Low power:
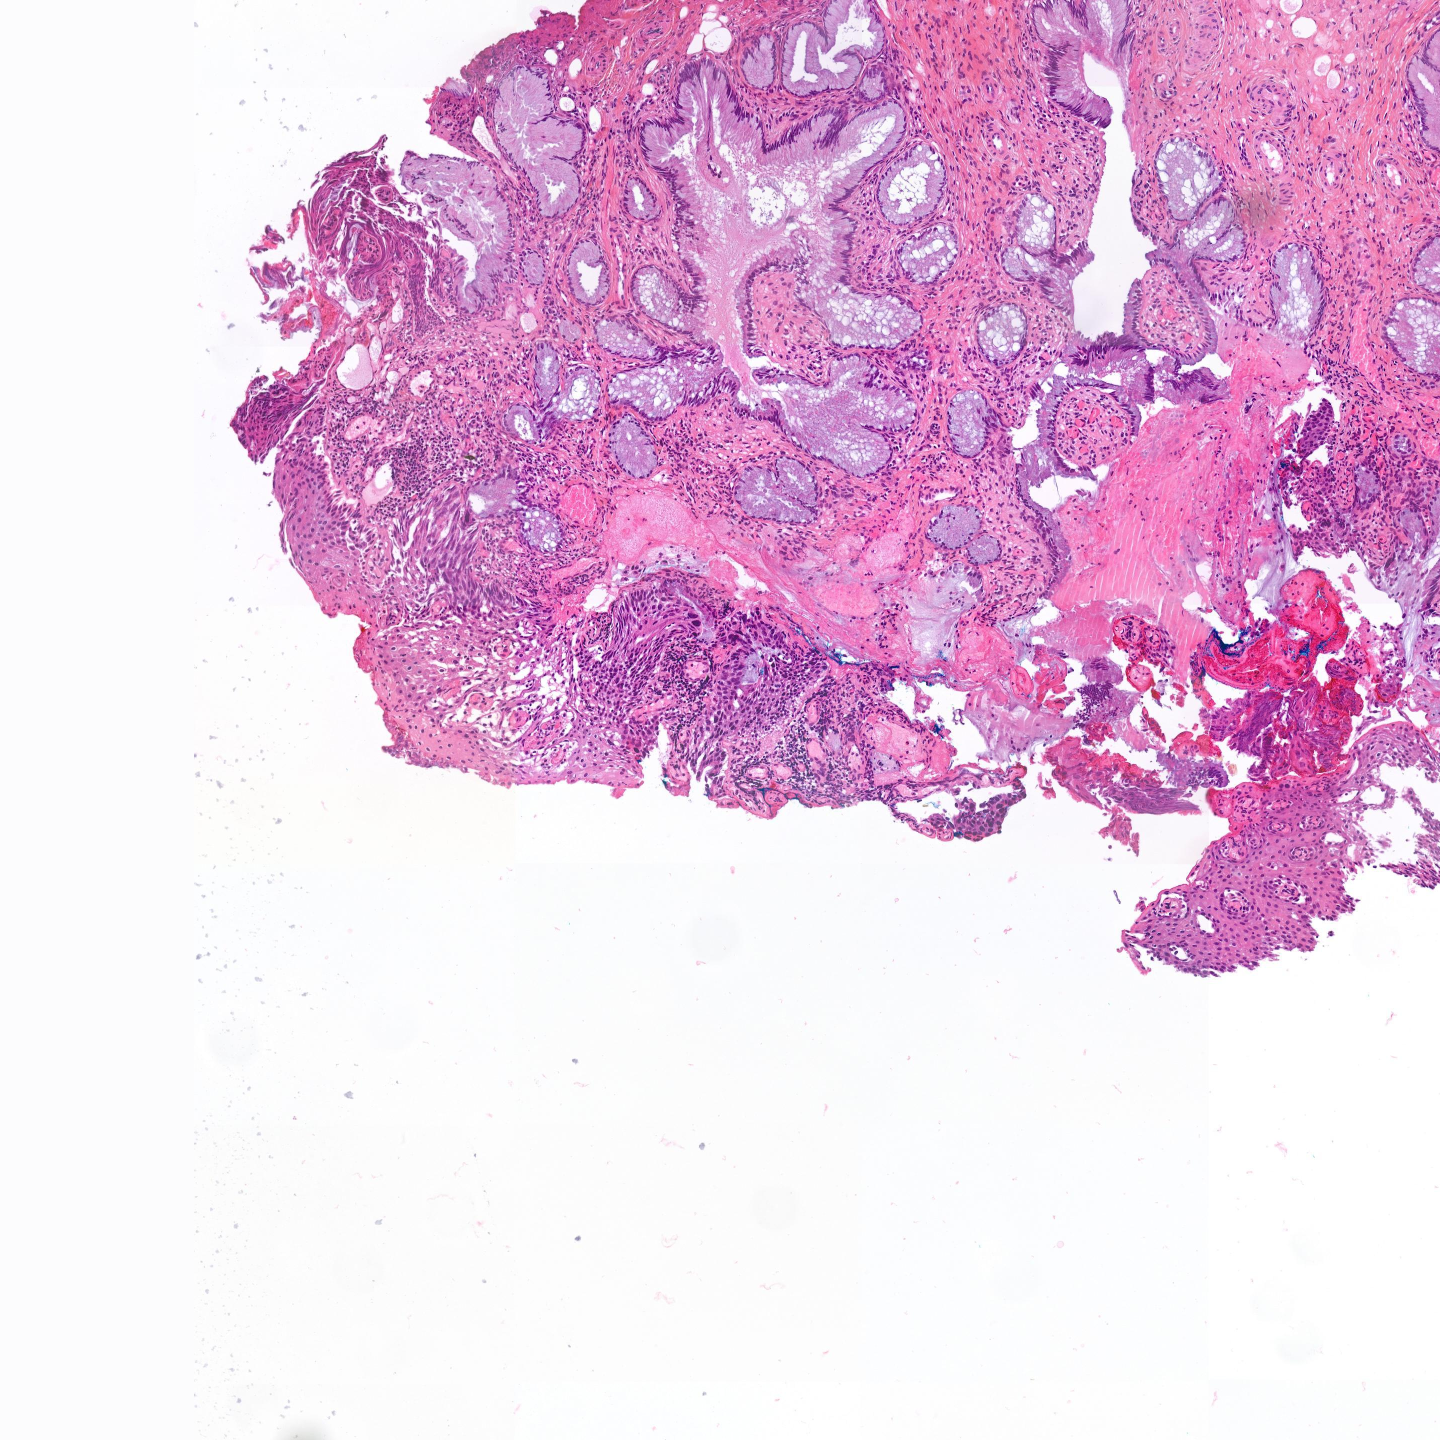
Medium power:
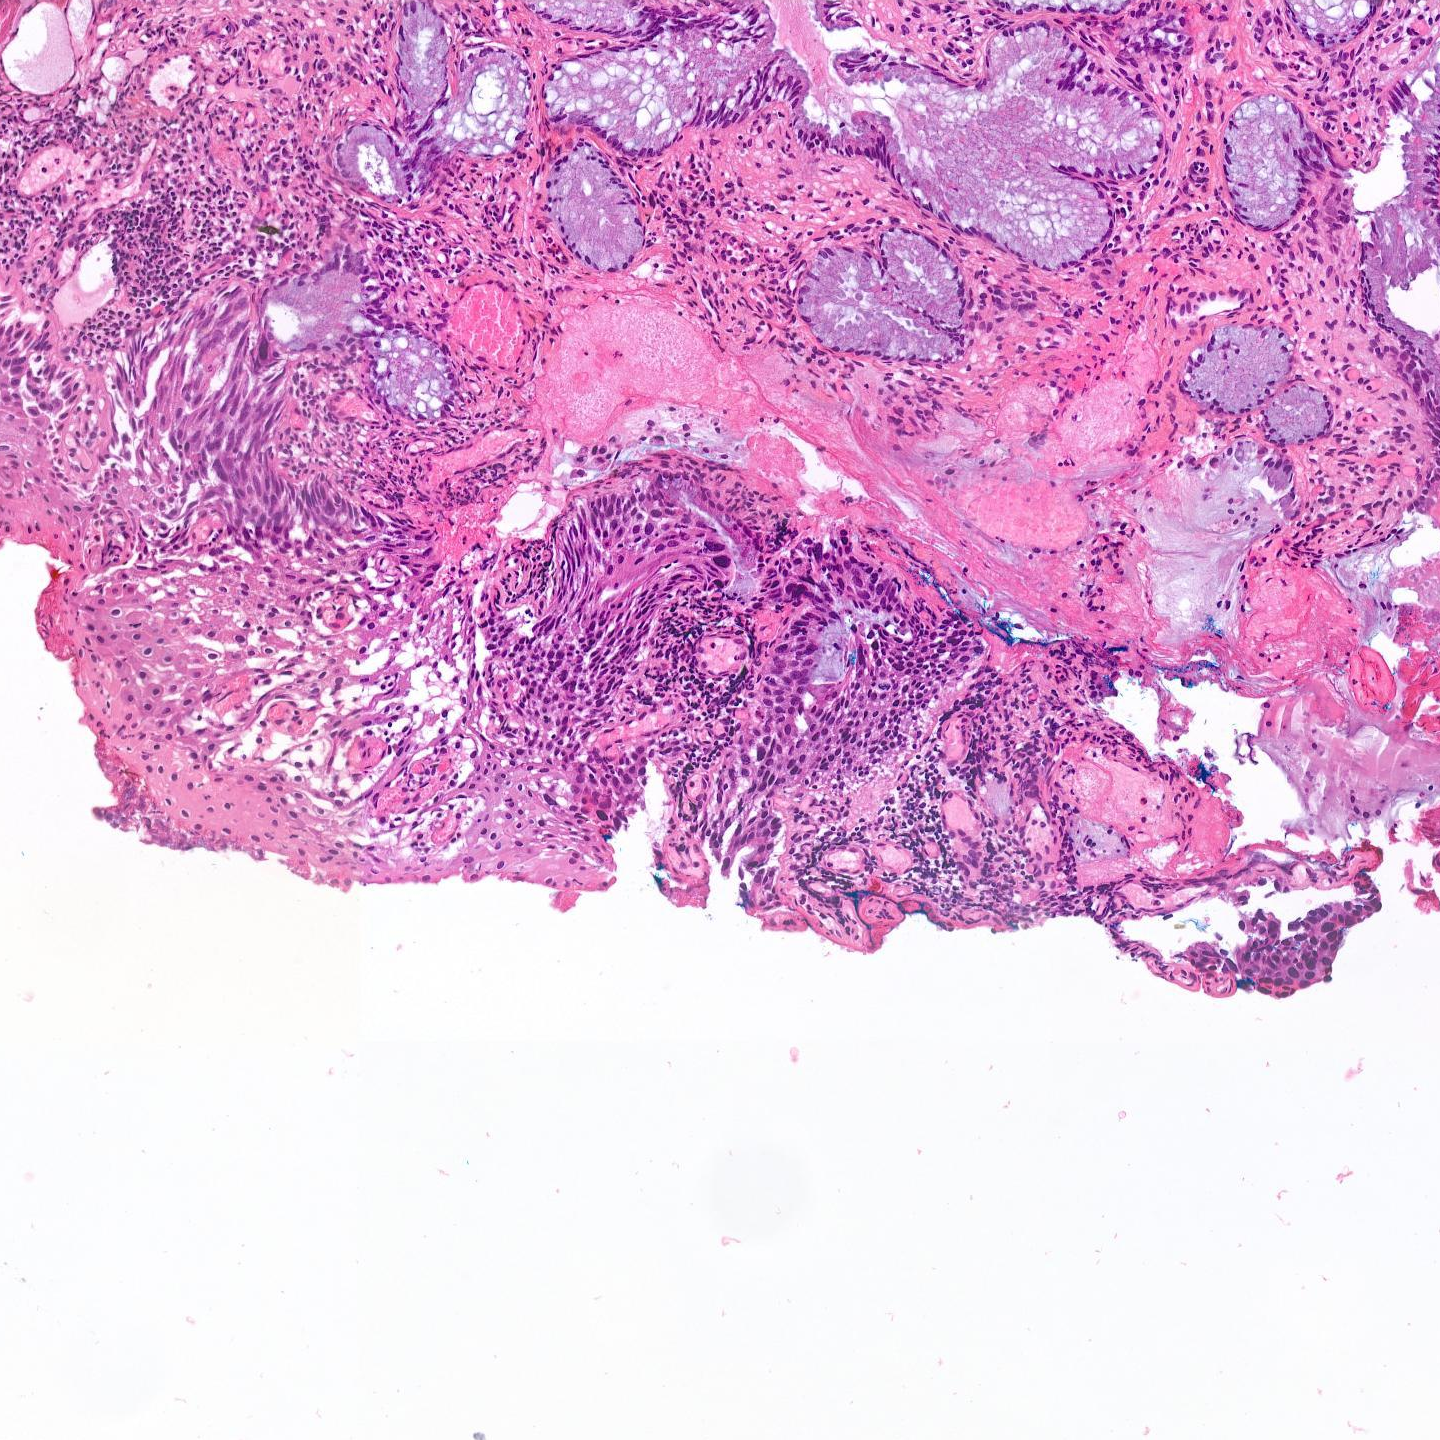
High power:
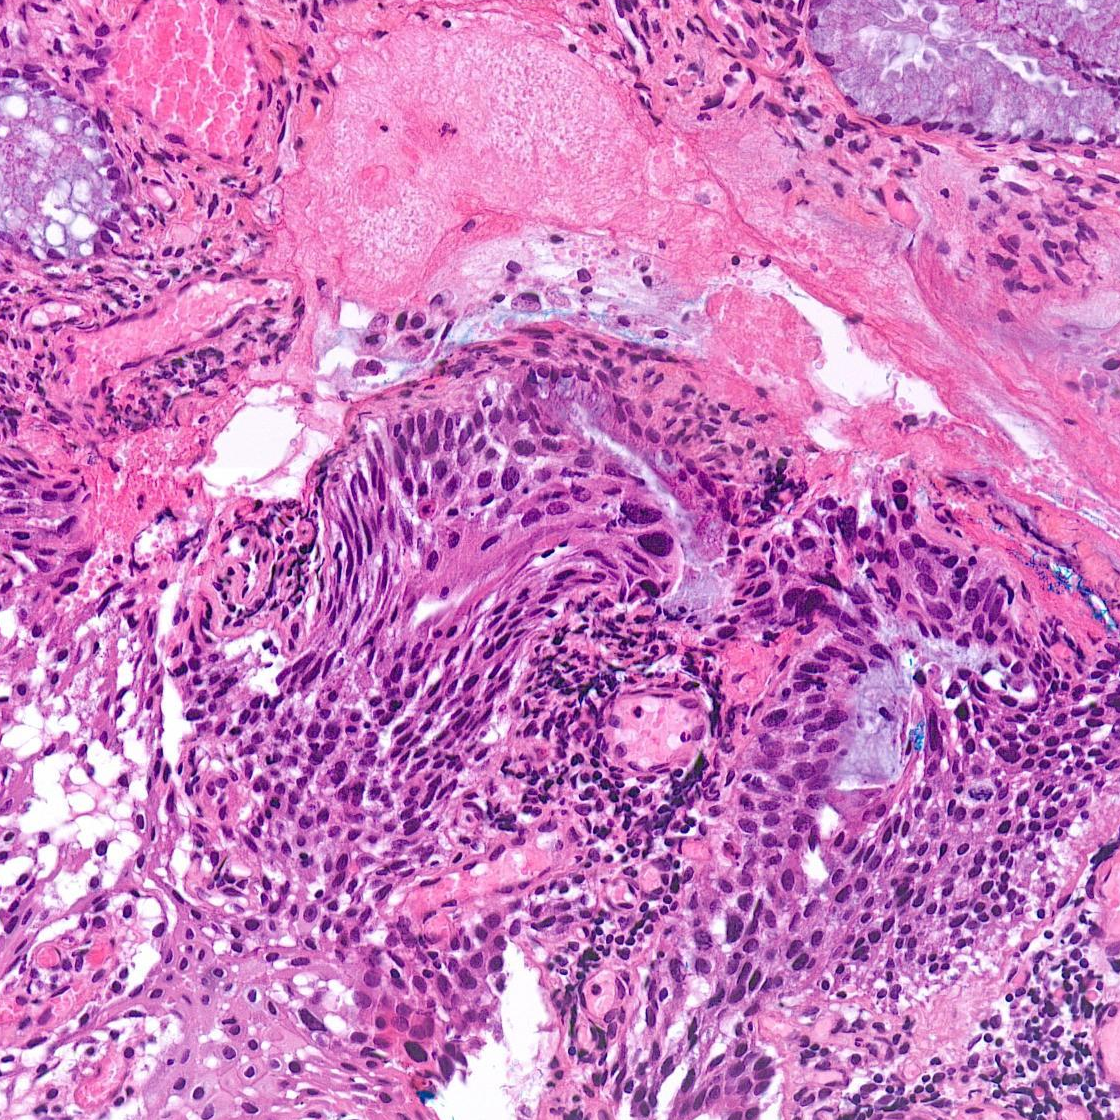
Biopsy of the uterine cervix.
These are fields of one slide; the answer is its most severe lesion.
Slide grade: HSIL (high-grade squamous intraepithelial lesion).